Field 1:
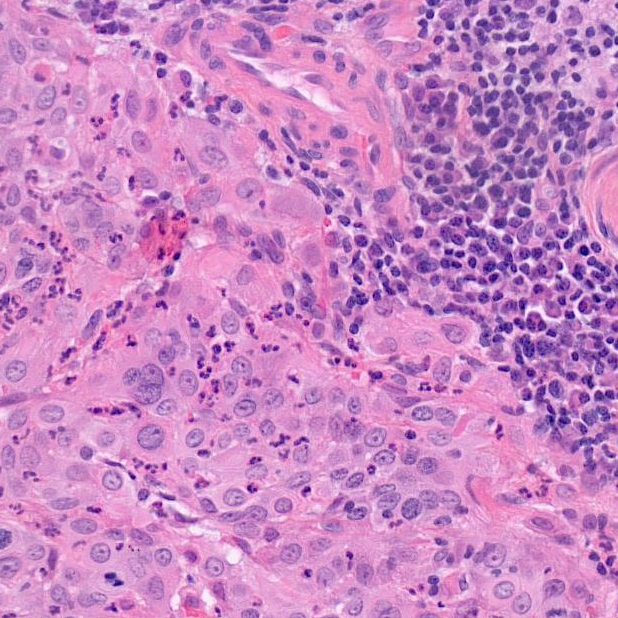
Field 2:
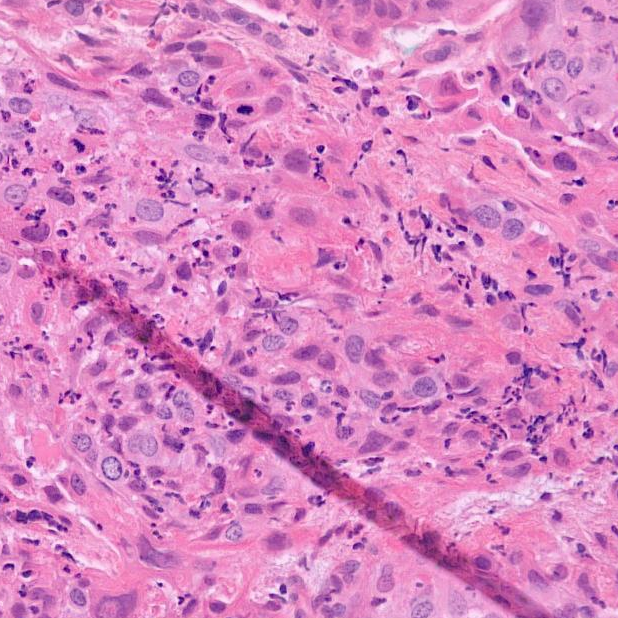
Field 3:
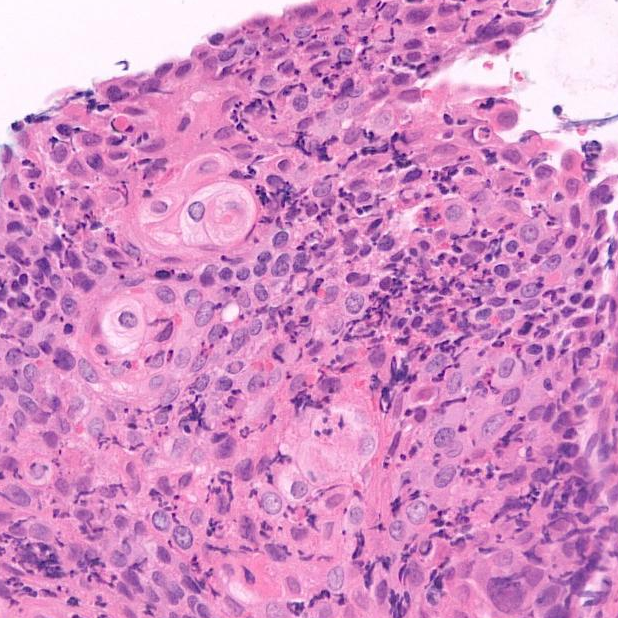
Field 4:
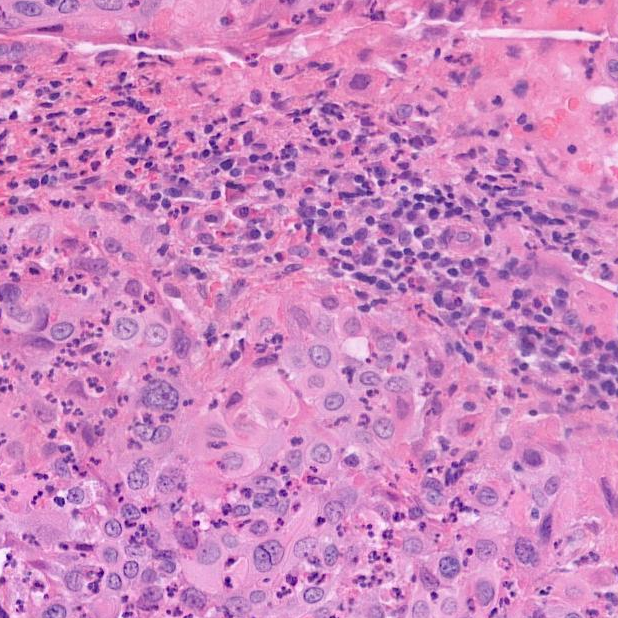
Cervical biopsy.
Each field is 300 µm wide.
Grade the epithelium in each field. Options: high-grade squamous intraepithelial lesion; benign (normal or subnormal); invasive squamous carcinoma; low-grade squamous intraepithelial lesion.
Field 1: invasive squamous carcinoma.
Field 2: invasive squamous carcinoma.
Field 3: invasive squamous carcinoma.
Field 4: invasive squamous carcinoma.